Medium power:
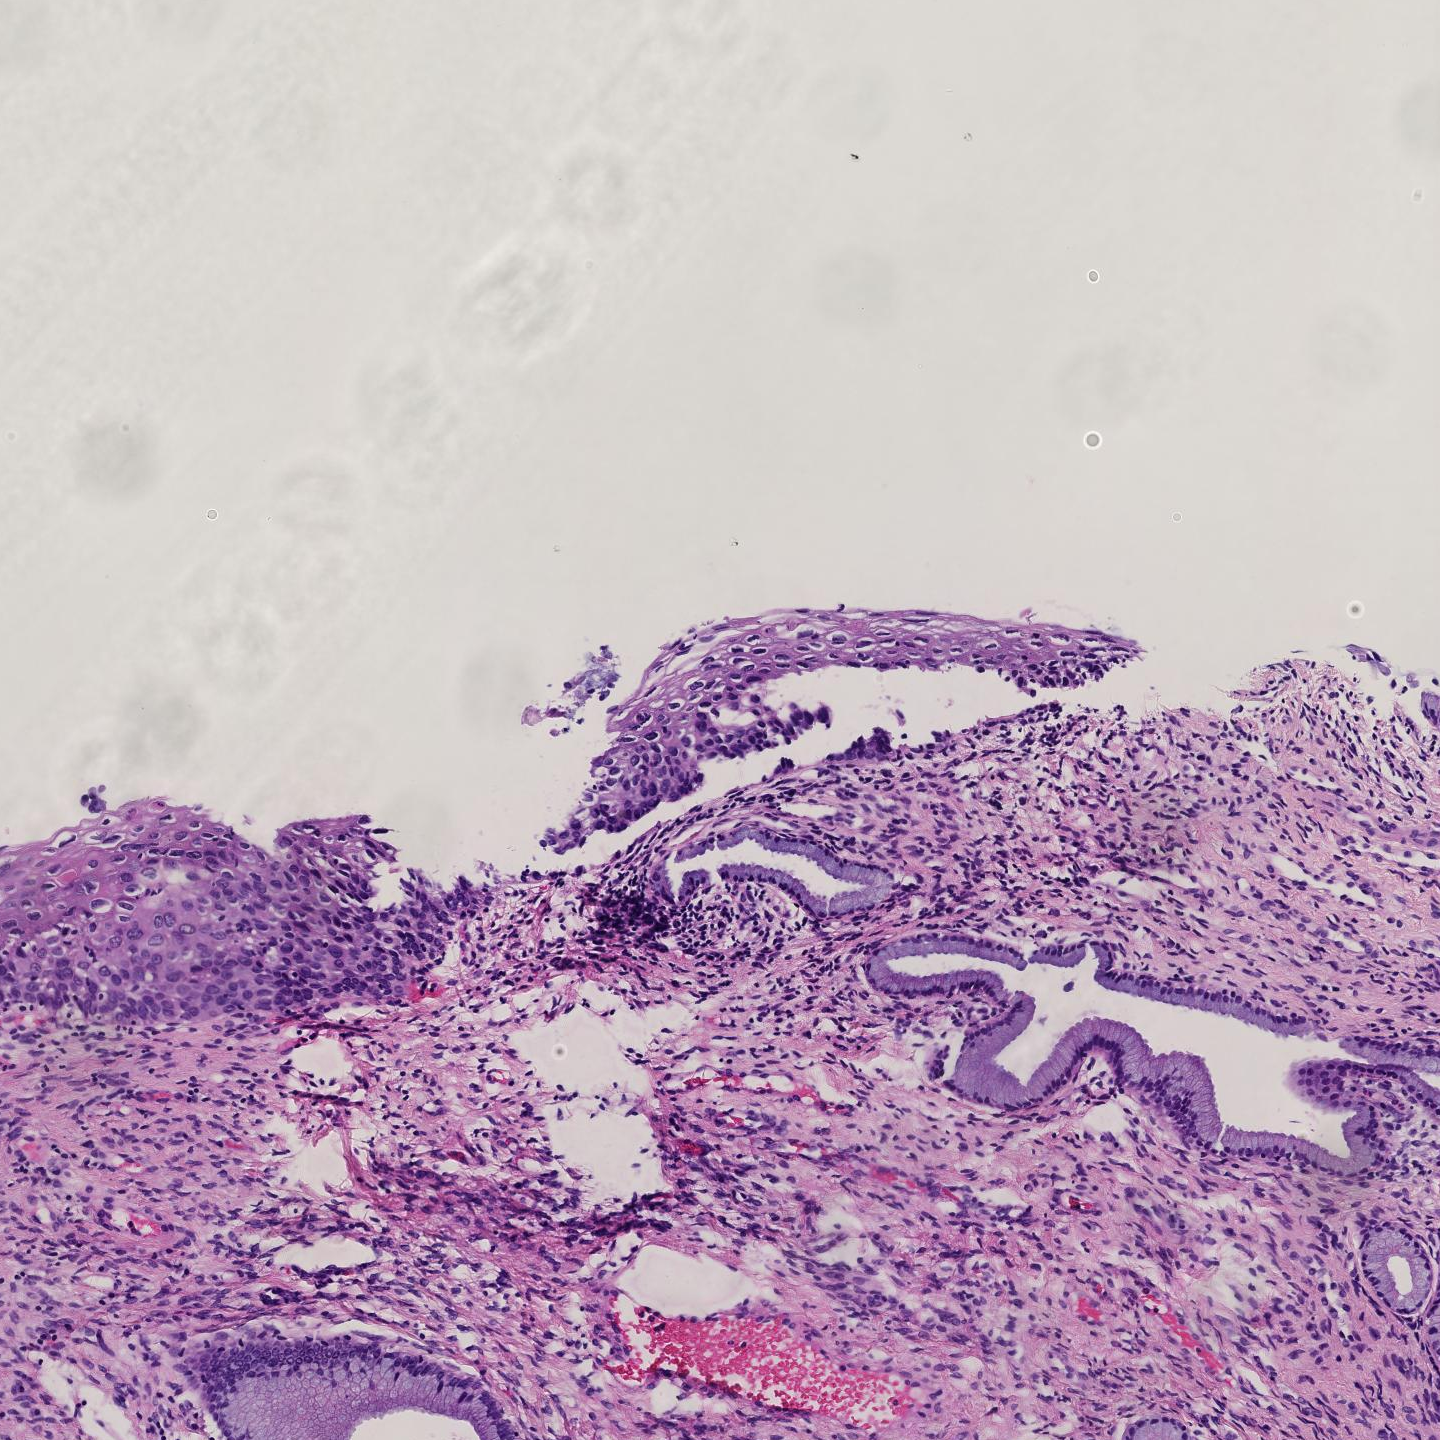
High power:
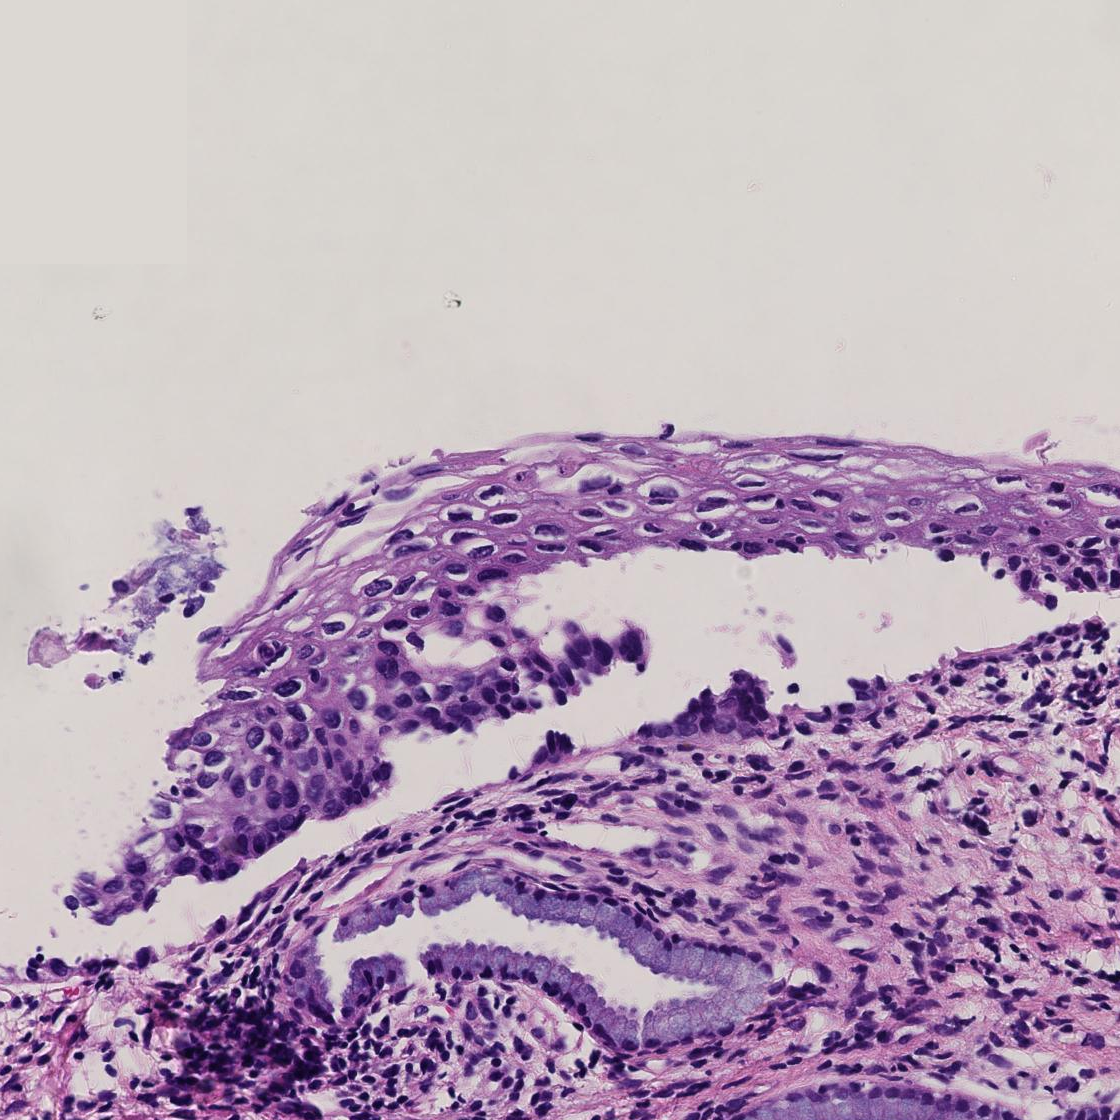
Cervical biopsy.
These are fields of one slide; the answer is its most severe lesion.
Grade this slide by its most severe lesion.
Low-grade squamous intraepithelial lesion.